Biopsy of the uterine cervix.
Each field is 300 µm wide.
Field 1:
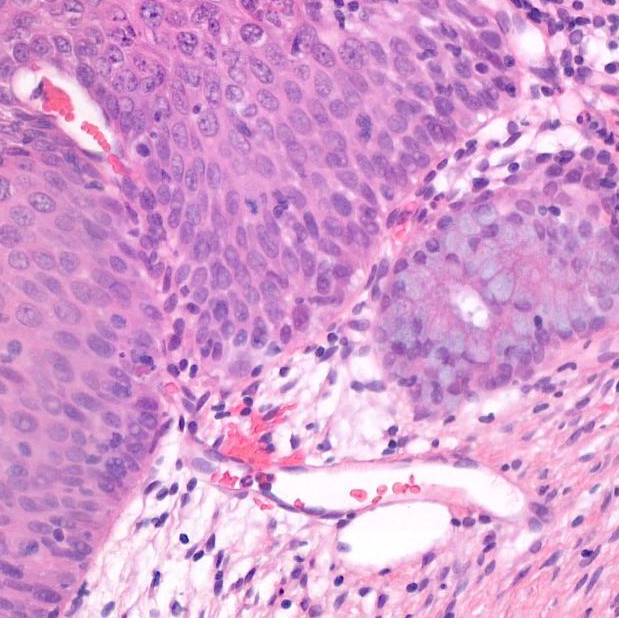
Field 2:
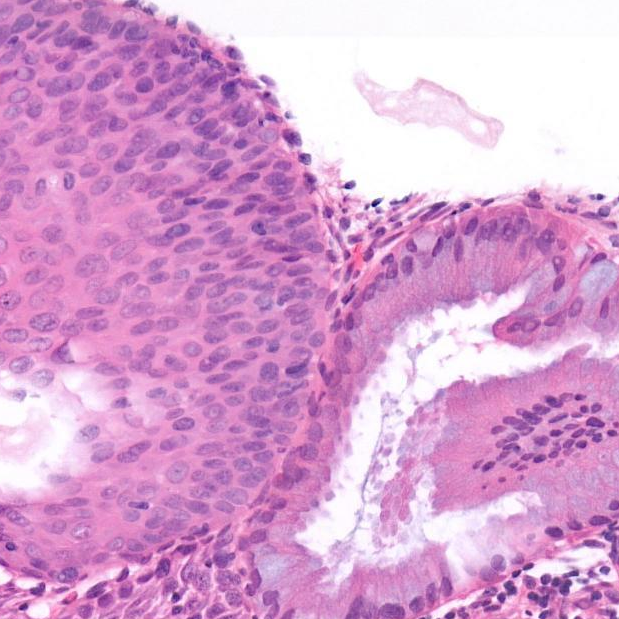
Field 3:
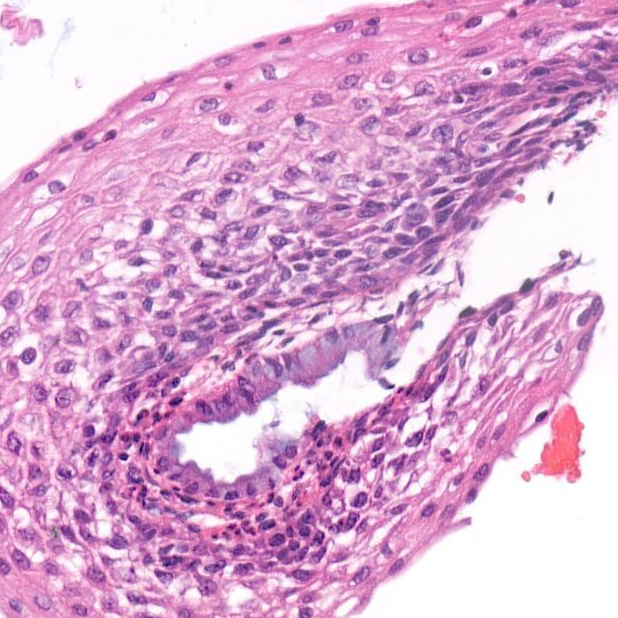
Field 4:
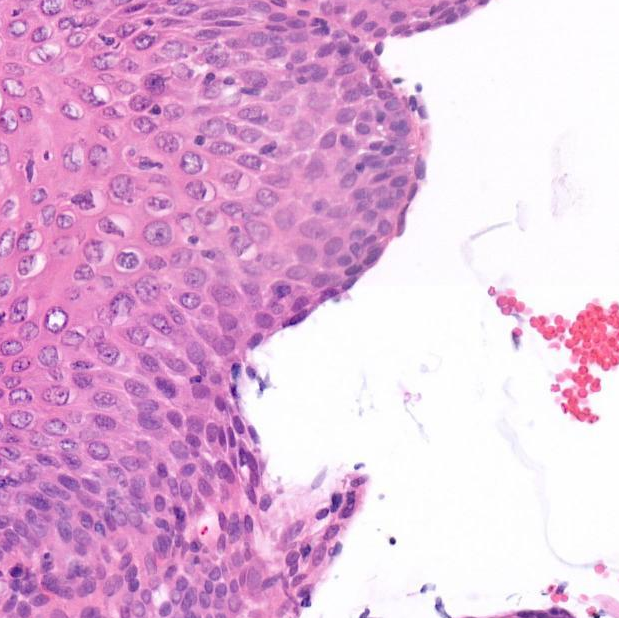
Field 1: high-grade squamous intraepithelial lesion.
Field 2: high-grade squamous intraepithelial lesion.
Field 3: low-grade squamous intraepithelial lesion.
Field 4: high-grade squamous intraepithelial lesion.